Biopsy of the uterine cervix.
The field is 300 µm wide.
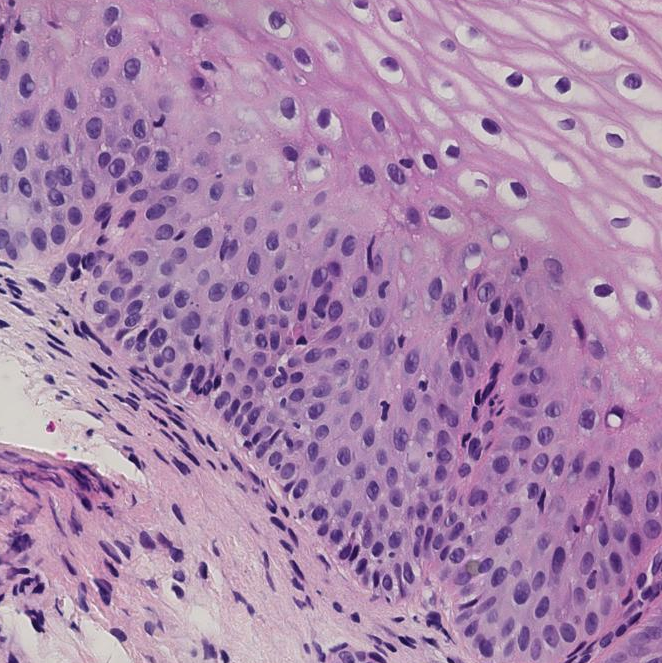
Benign (normal or subnormal).